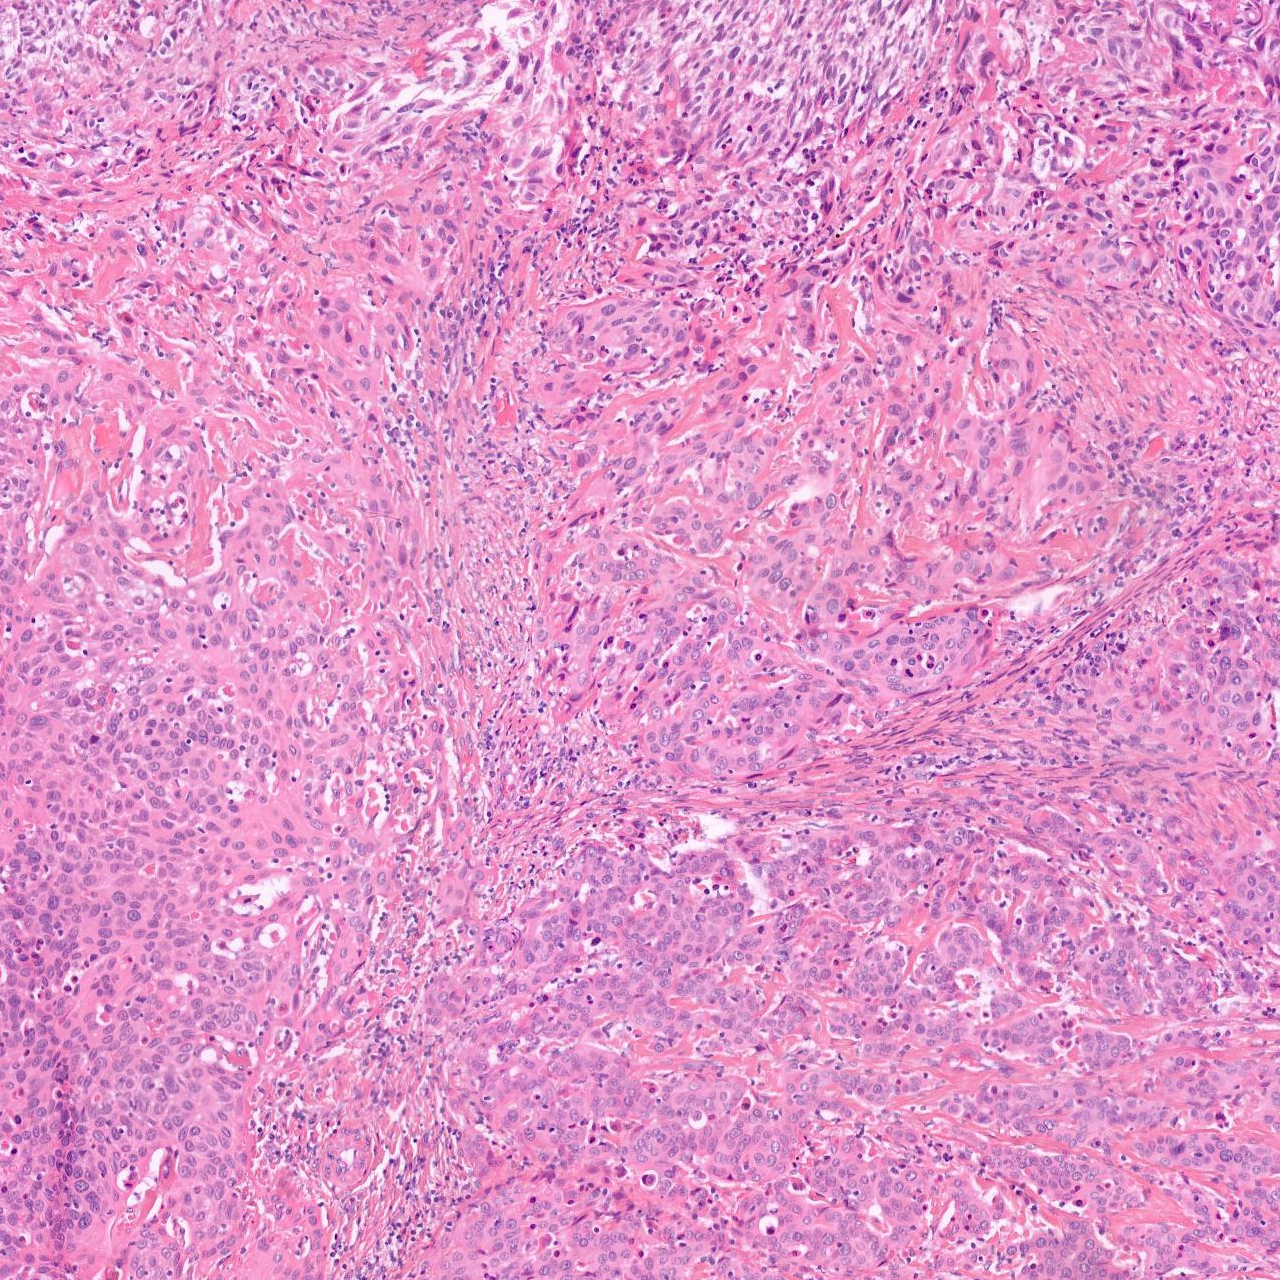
Biopsy of the uterine cervix.
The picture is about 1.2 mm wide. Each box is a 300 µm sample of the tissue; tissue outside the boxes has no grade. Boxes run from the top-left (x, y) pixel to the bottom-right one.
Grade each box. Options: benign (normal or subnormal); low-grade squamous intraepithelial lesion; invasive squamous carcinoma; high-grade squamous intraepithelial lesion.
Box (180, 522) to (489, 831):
Invasive squamous carcinoma.
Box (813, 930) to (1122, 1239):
Invasive squamous carcinoma.
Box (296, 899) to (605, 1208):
Invasive squamous carcinoma.